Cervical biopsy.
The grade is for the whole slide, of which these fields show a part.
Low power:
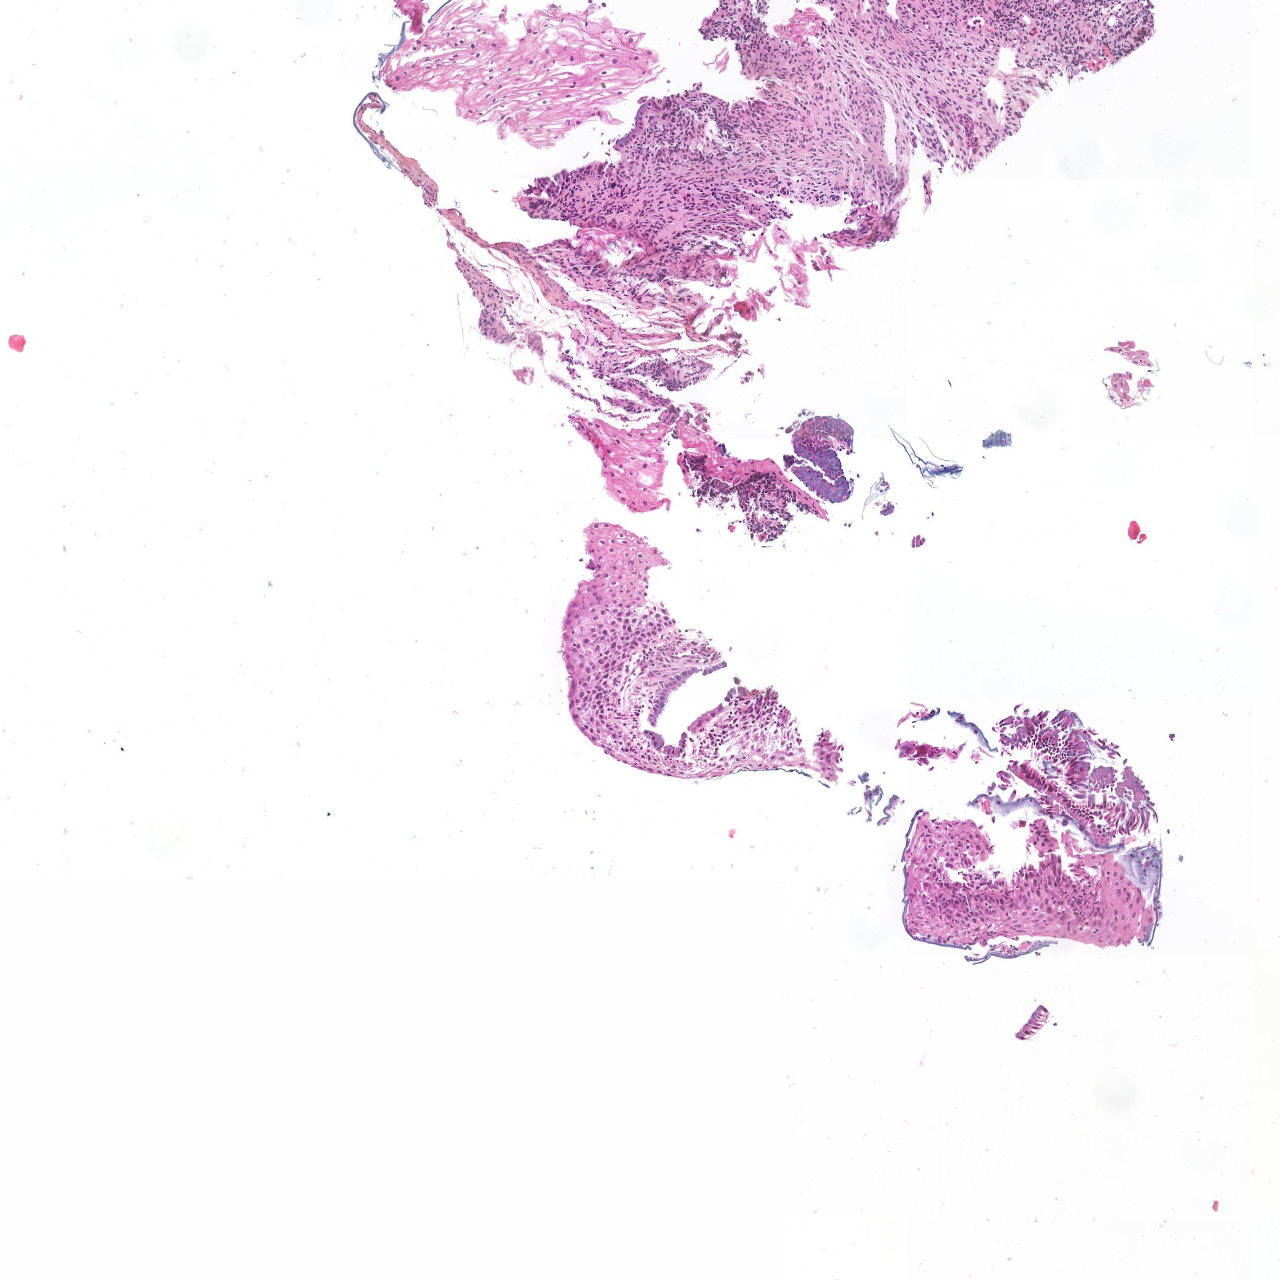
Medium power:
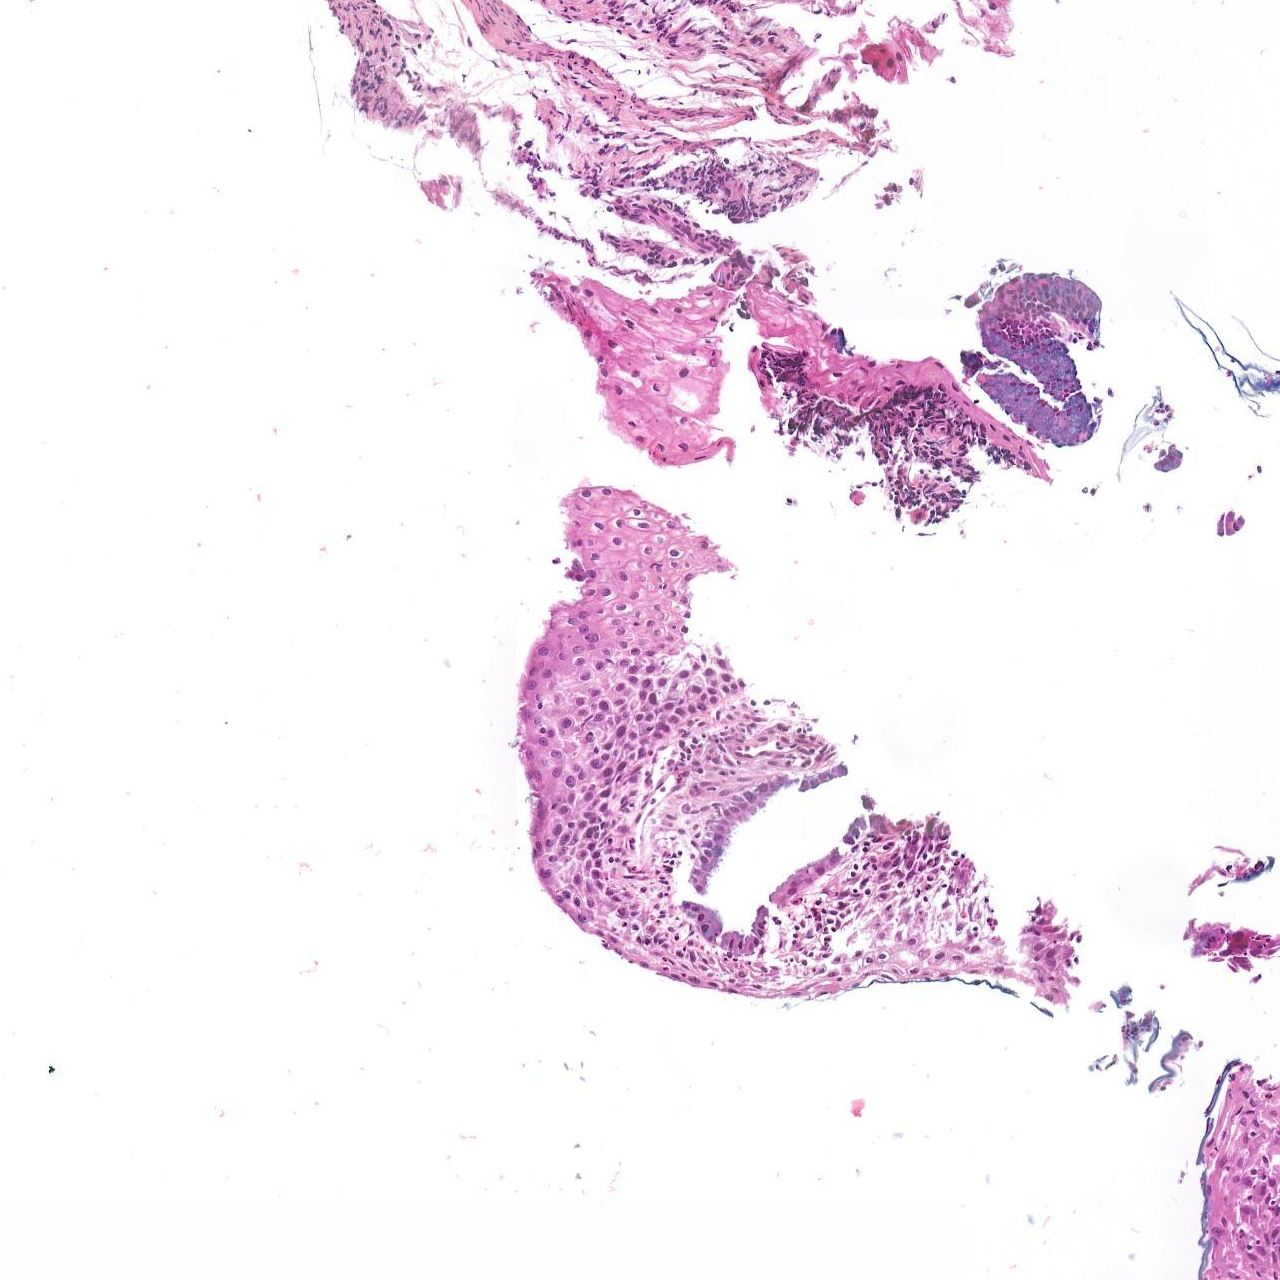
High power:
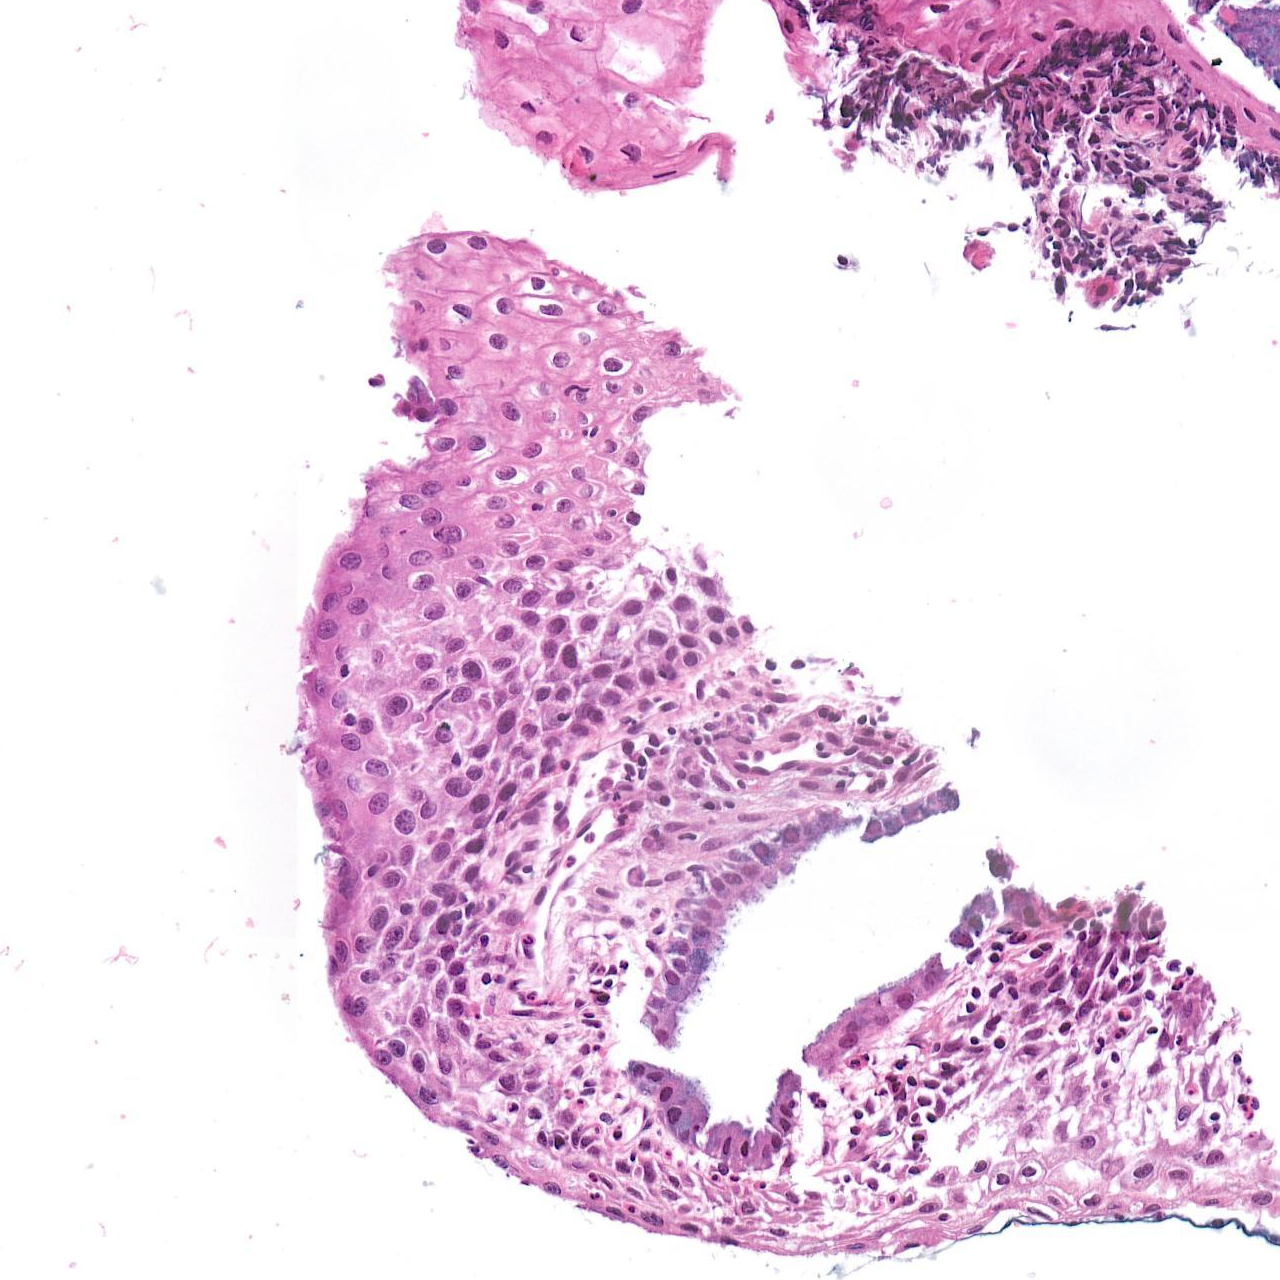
Benign (normal or subnormal).